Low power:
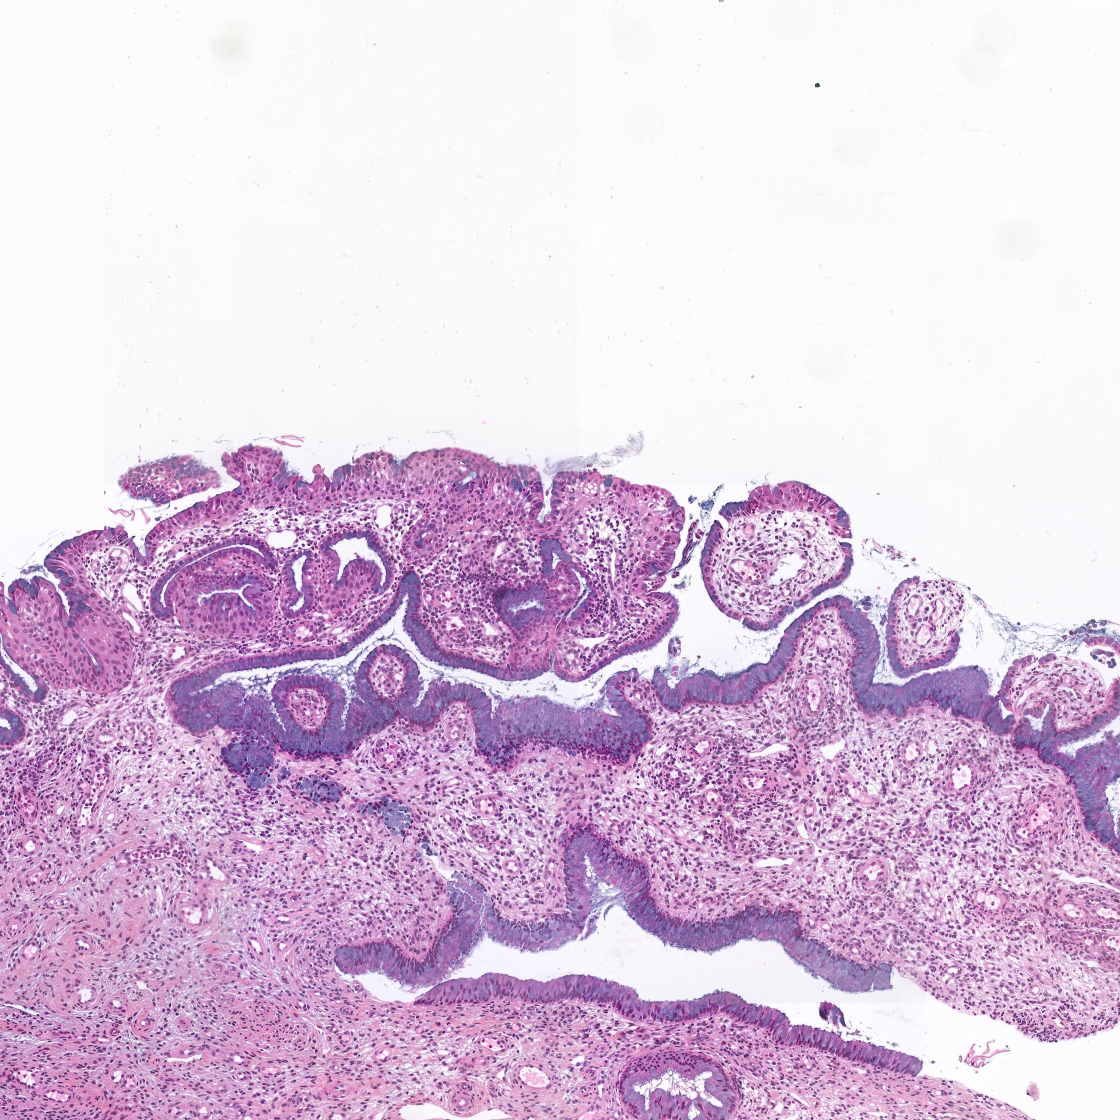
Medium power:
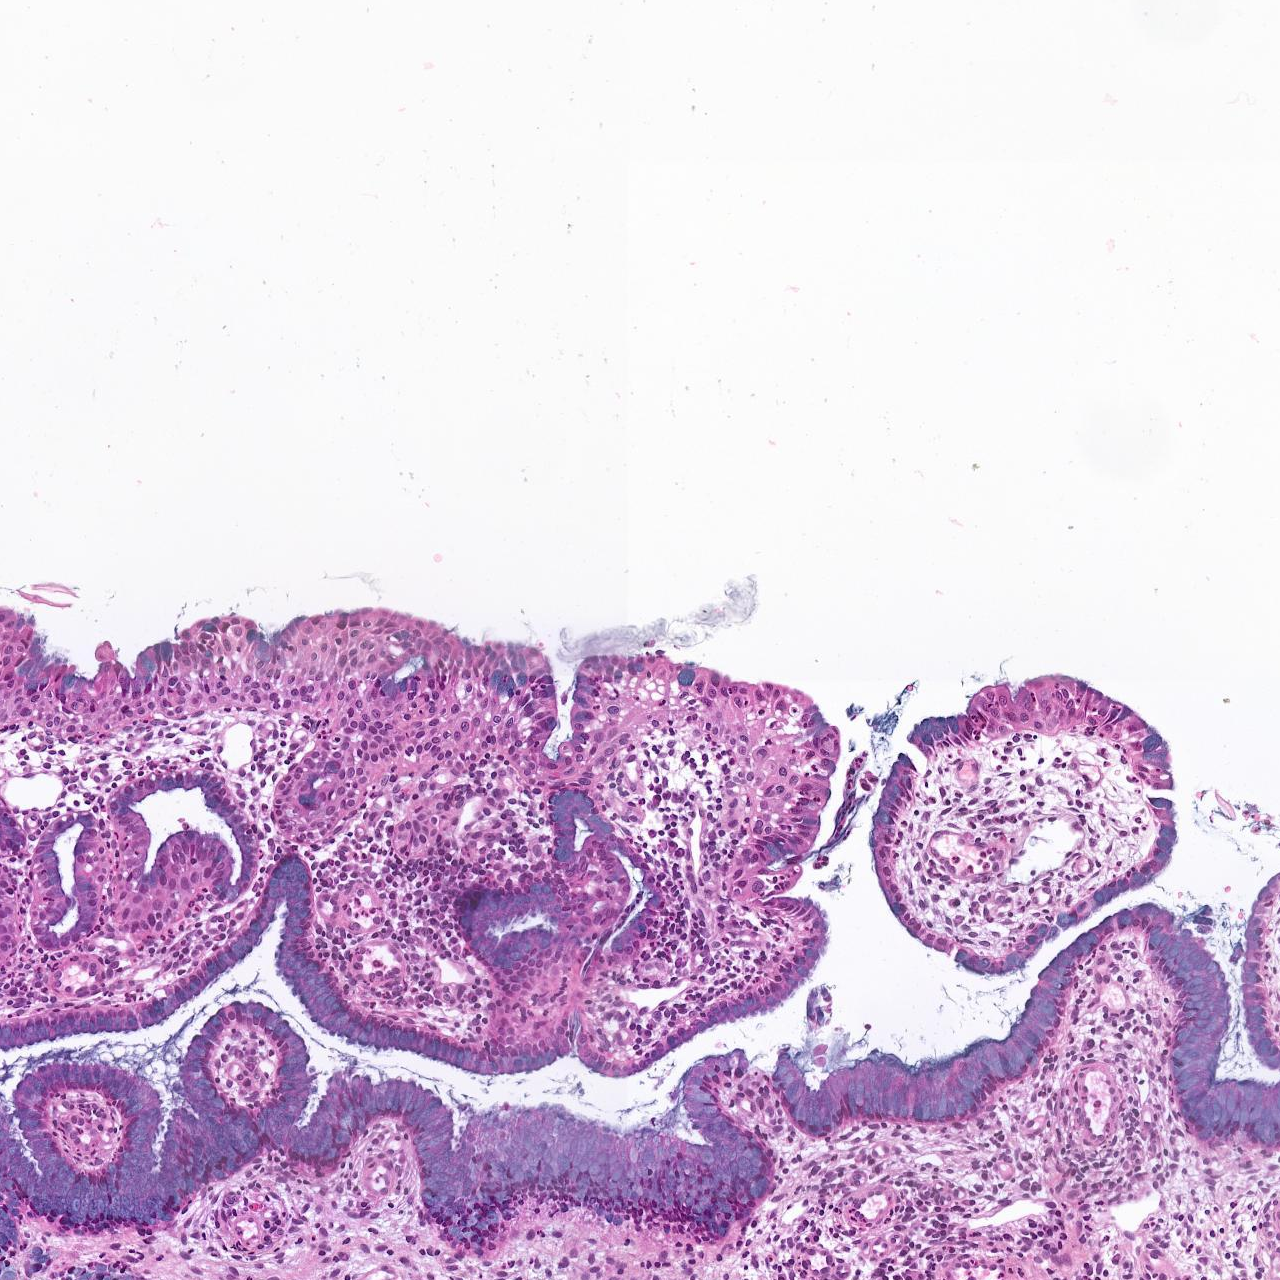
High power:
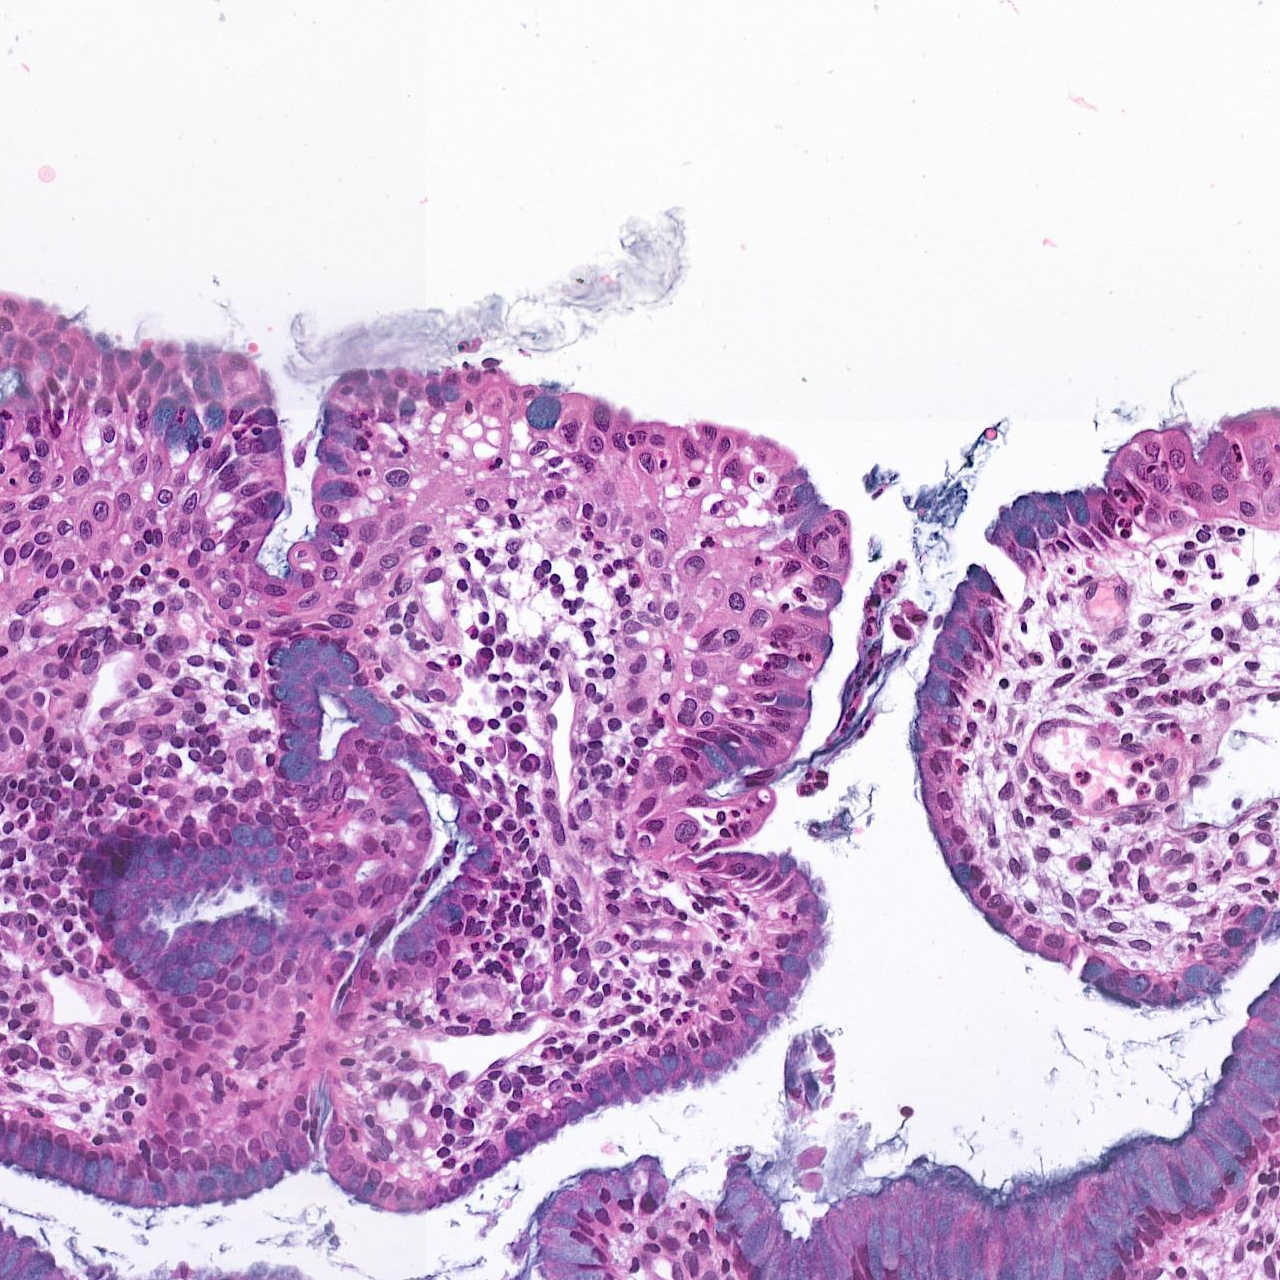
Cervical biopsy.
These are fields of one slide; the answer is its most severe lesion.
Slide grade: LSIL (low-grade squamous intraepithelial lesion).